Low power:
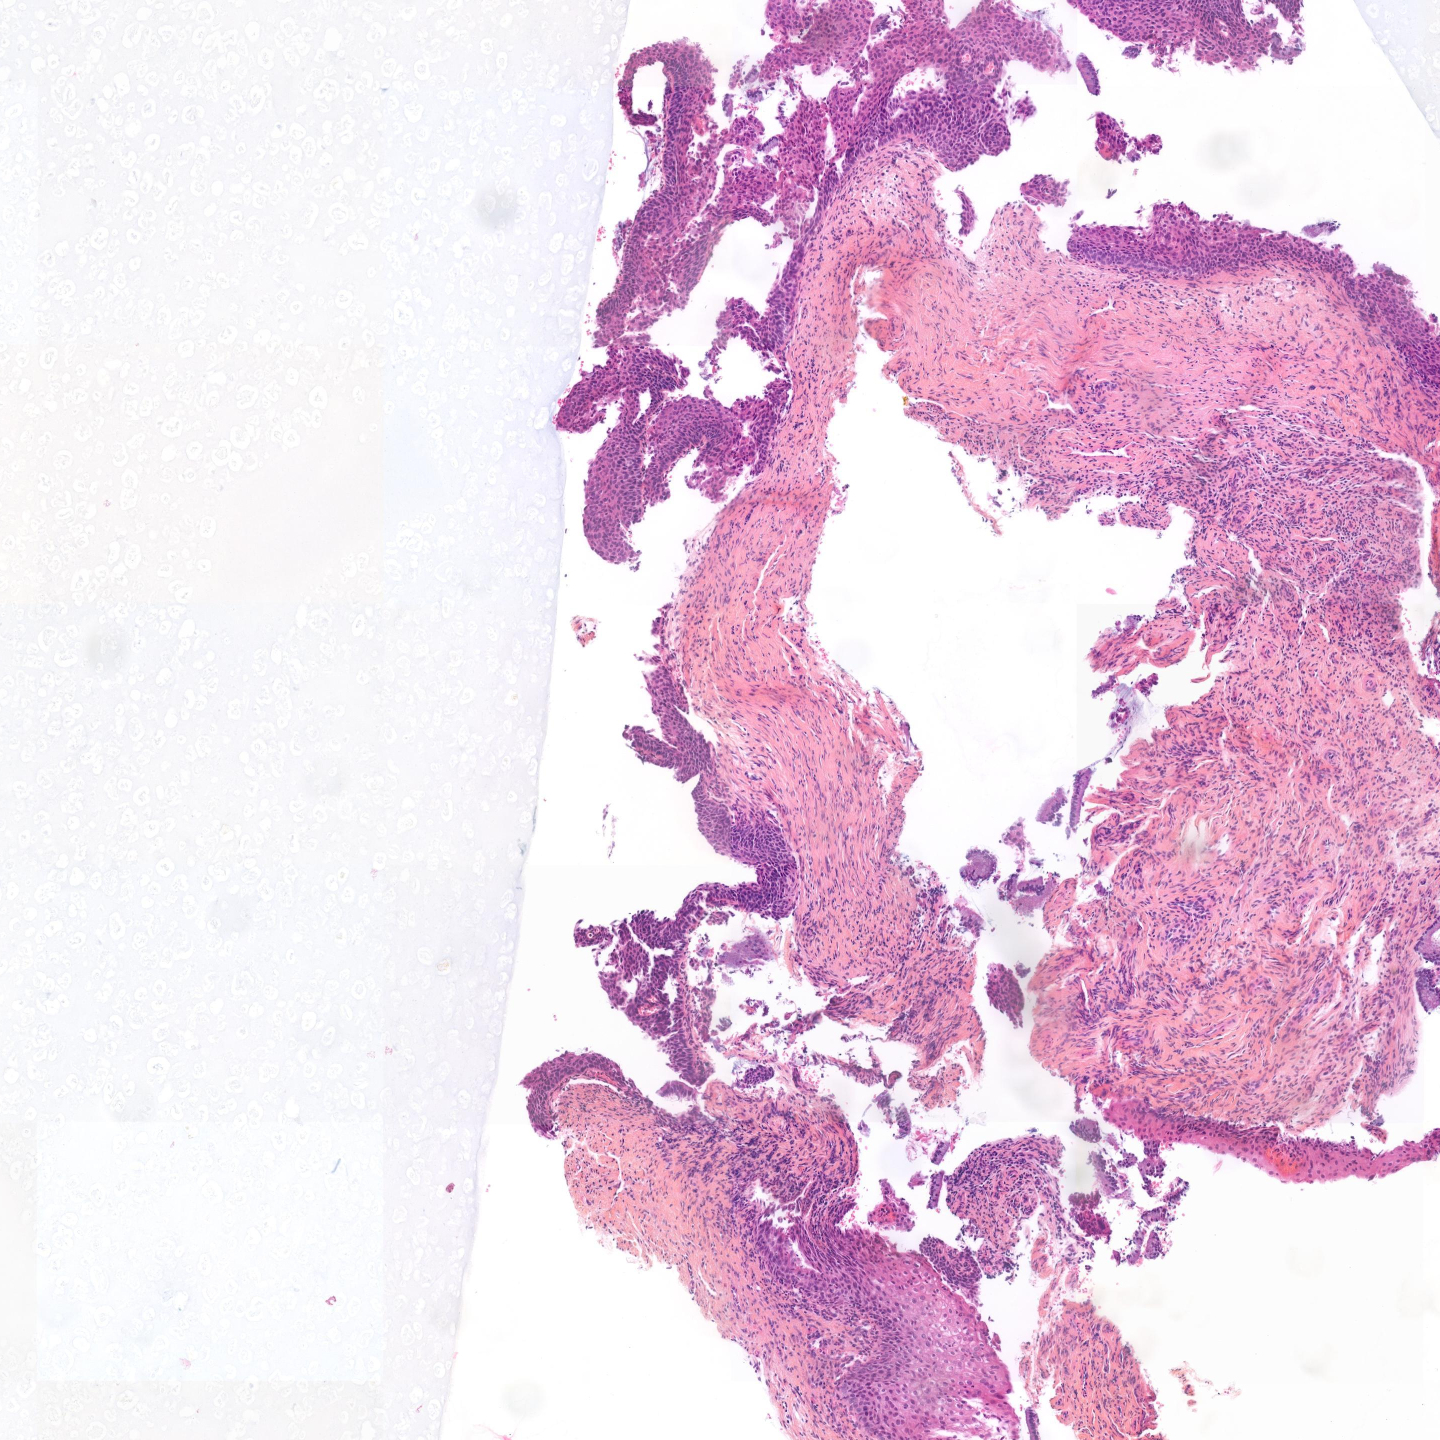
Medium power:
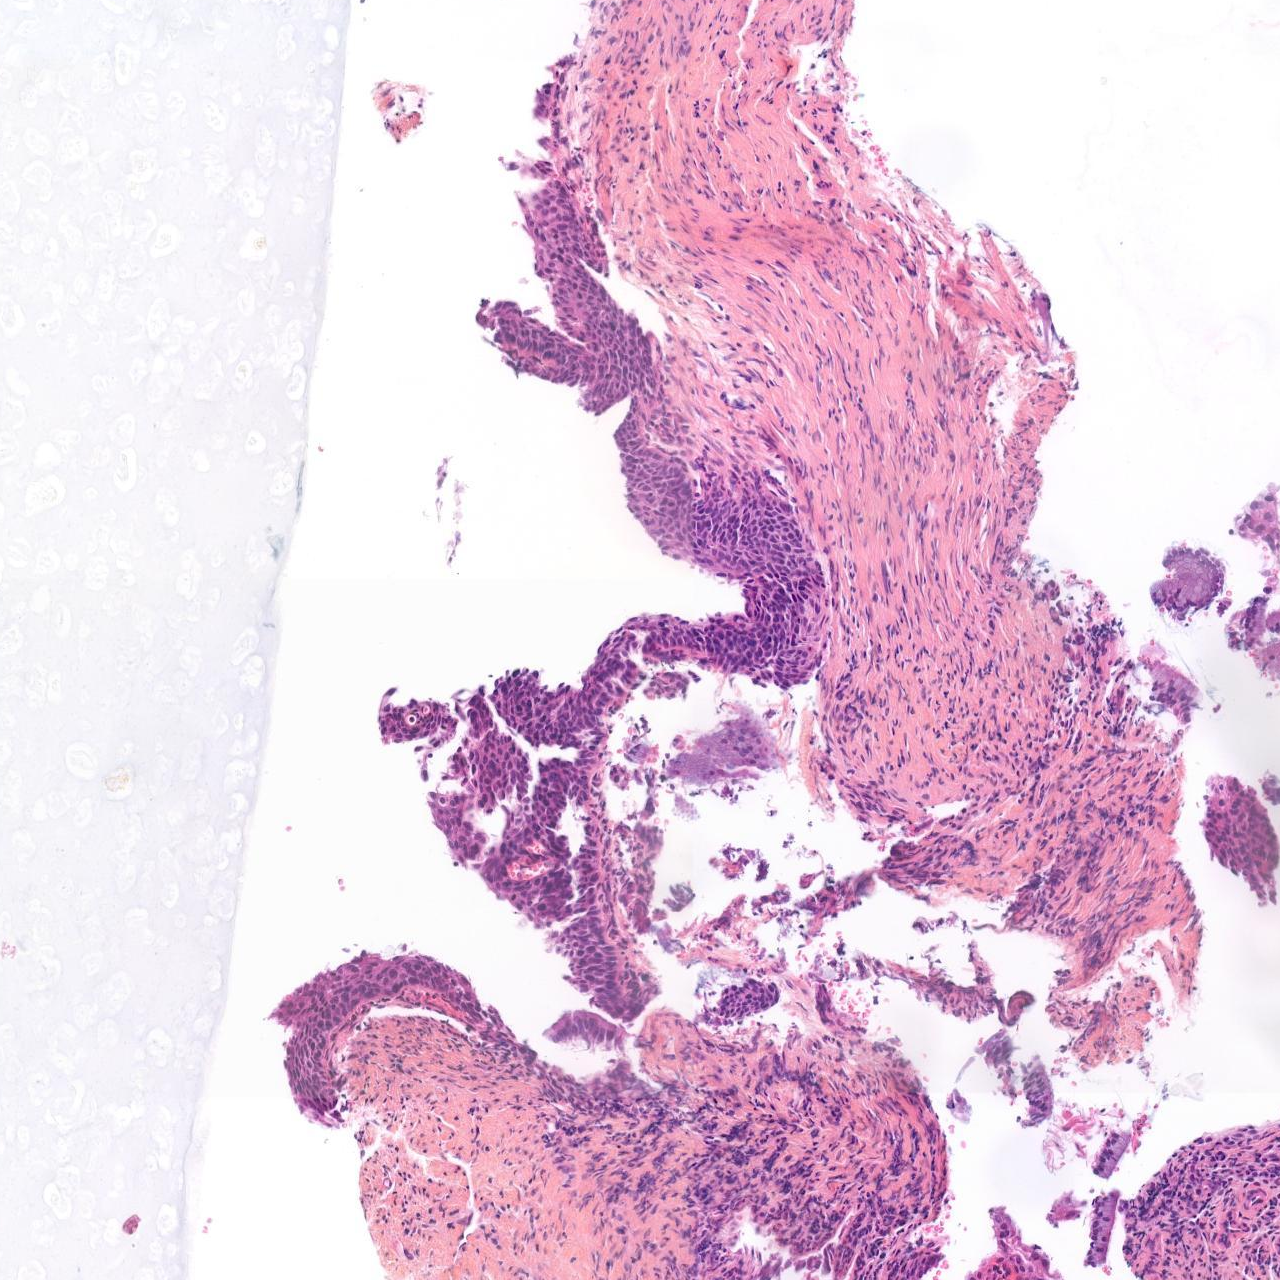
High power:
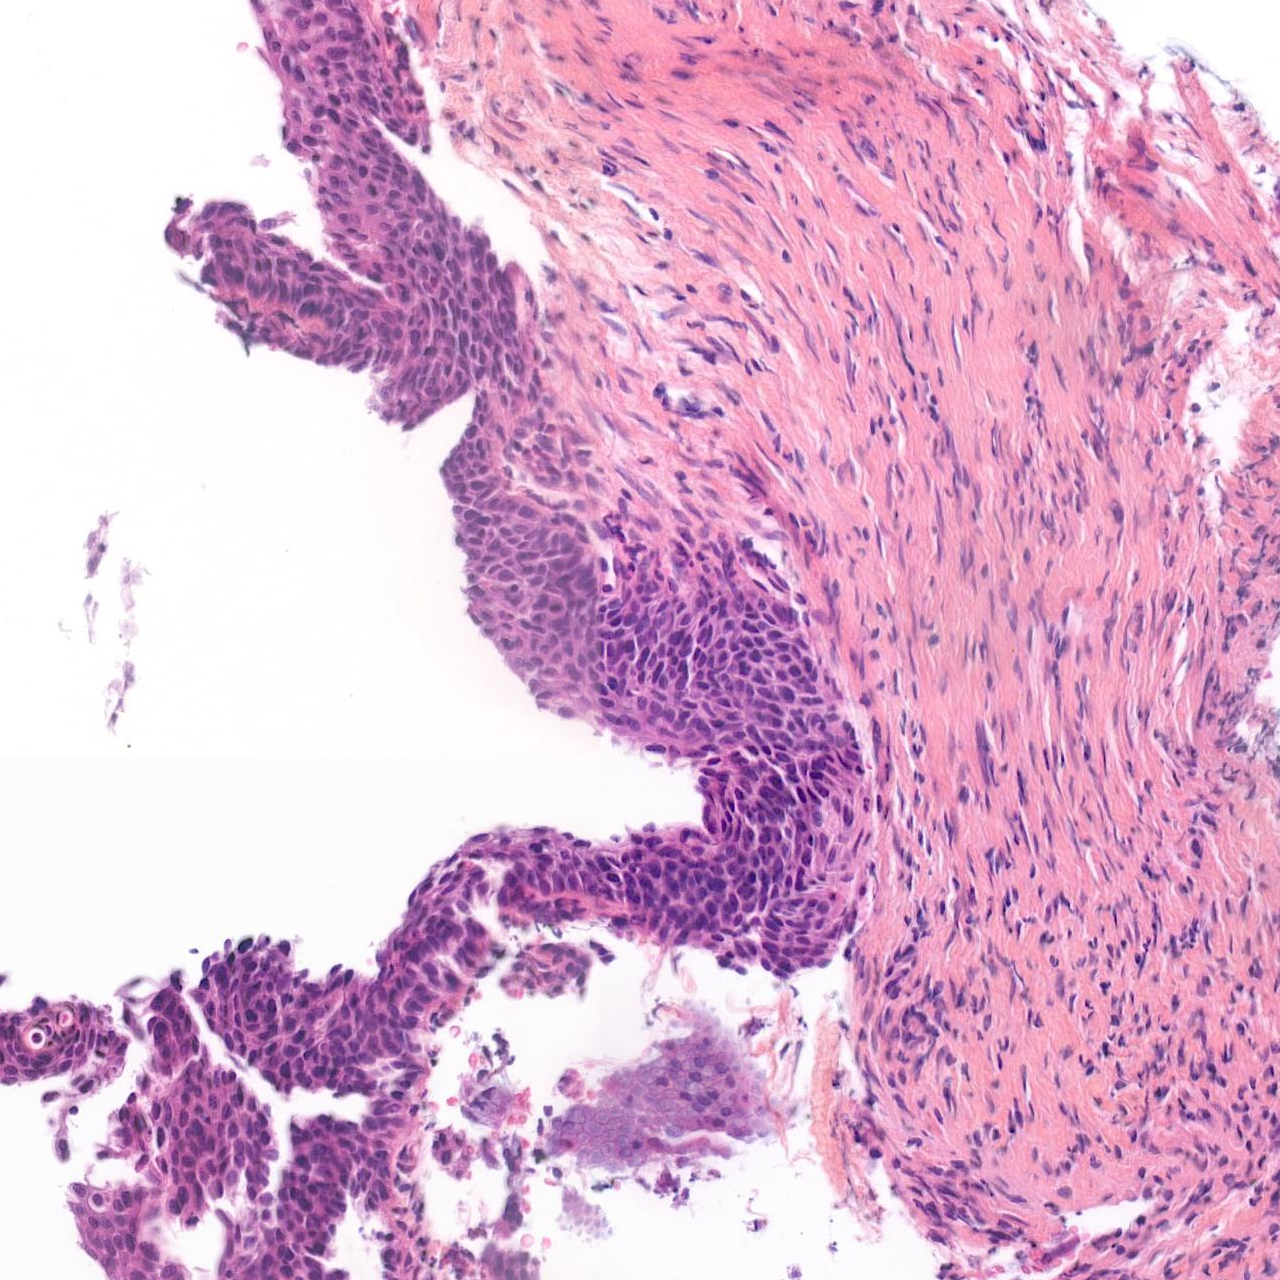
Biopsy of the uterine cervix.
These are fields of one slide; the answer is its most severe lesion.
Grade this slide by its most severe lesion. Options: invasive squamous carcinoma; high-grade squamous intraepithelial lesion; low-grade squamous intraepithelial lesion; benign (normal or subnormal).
High-grade squamous intraepithelial lesion.